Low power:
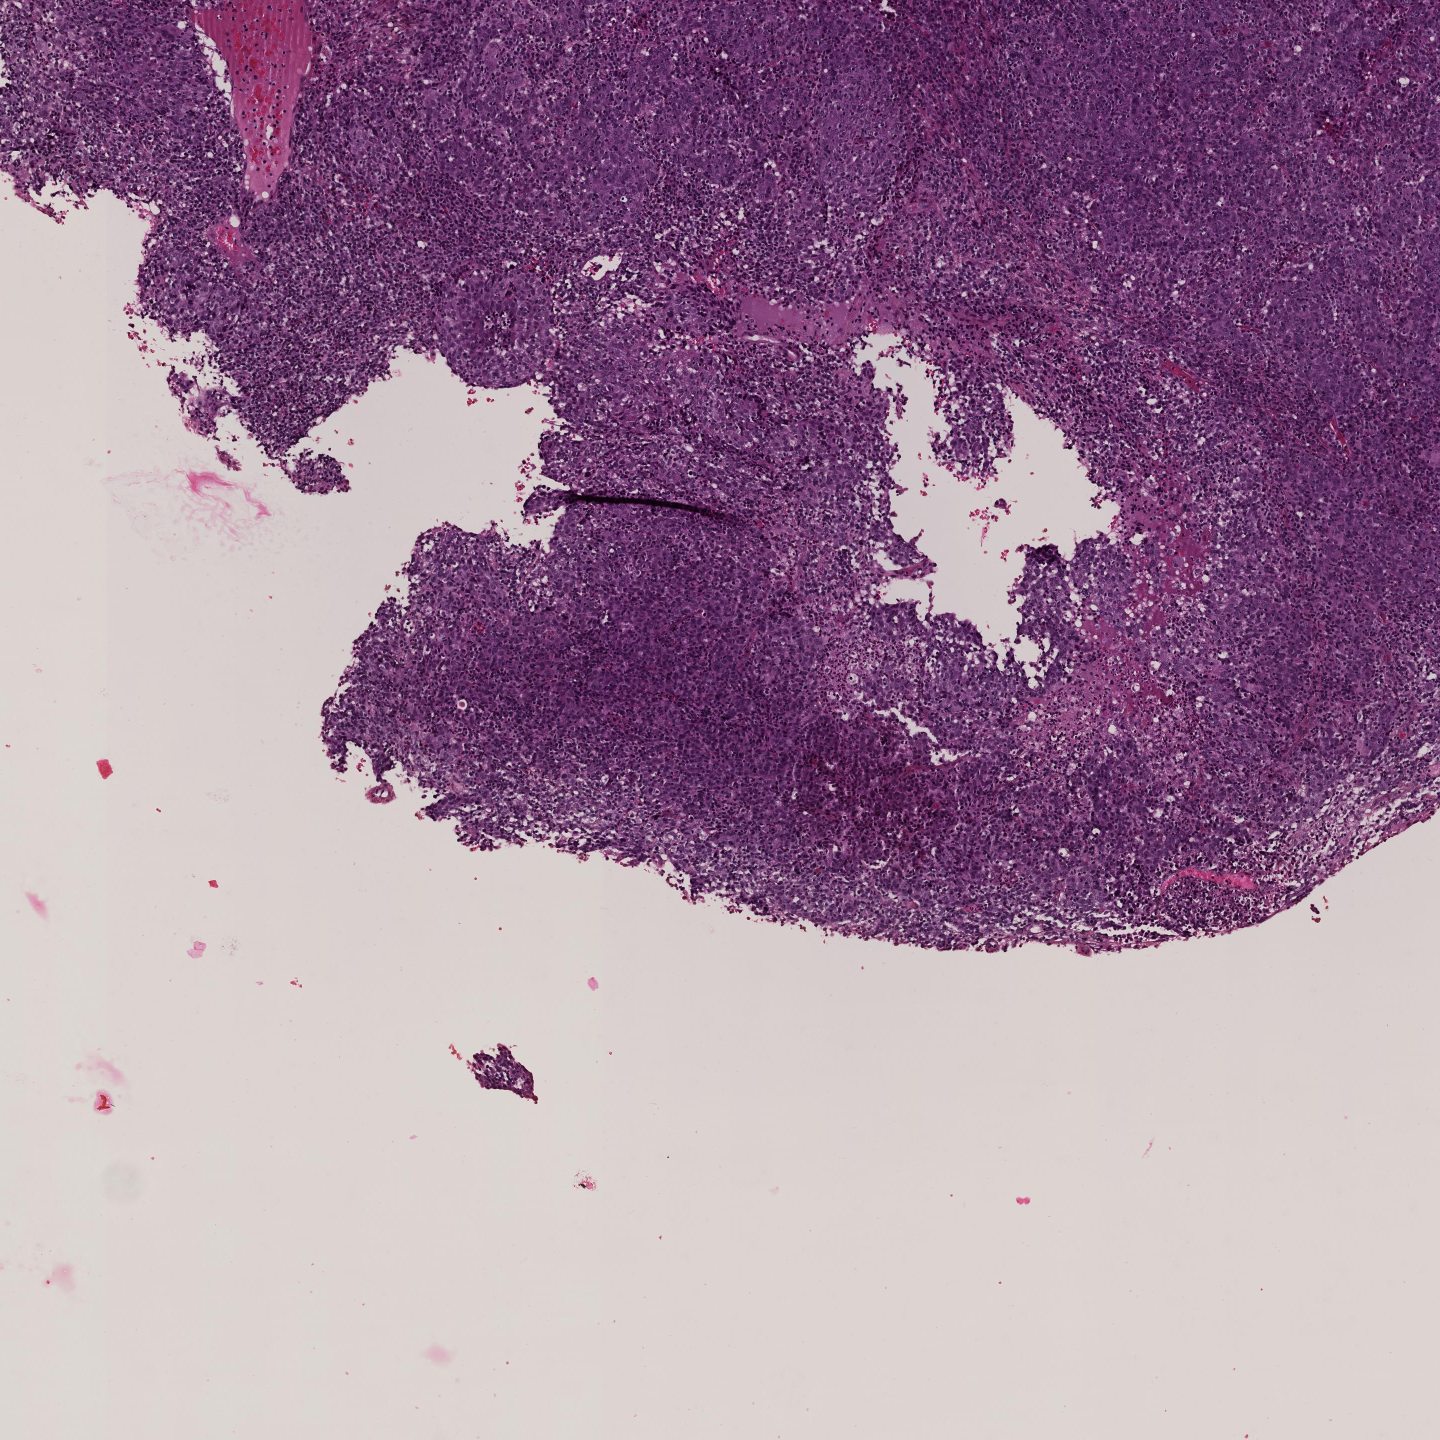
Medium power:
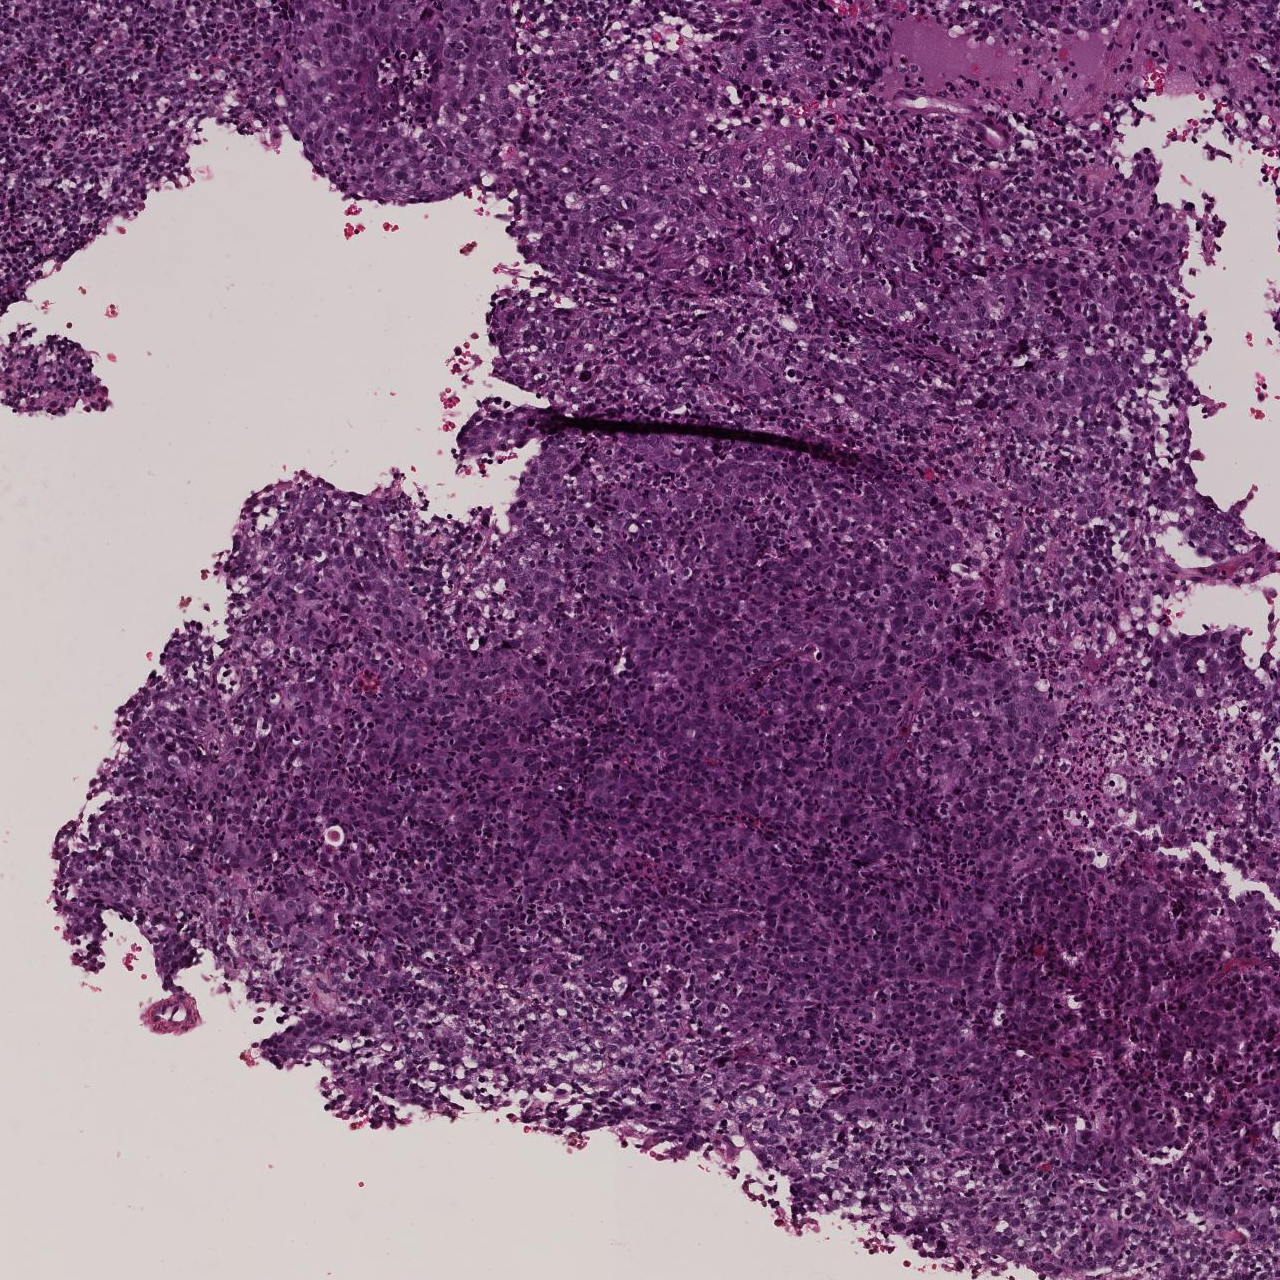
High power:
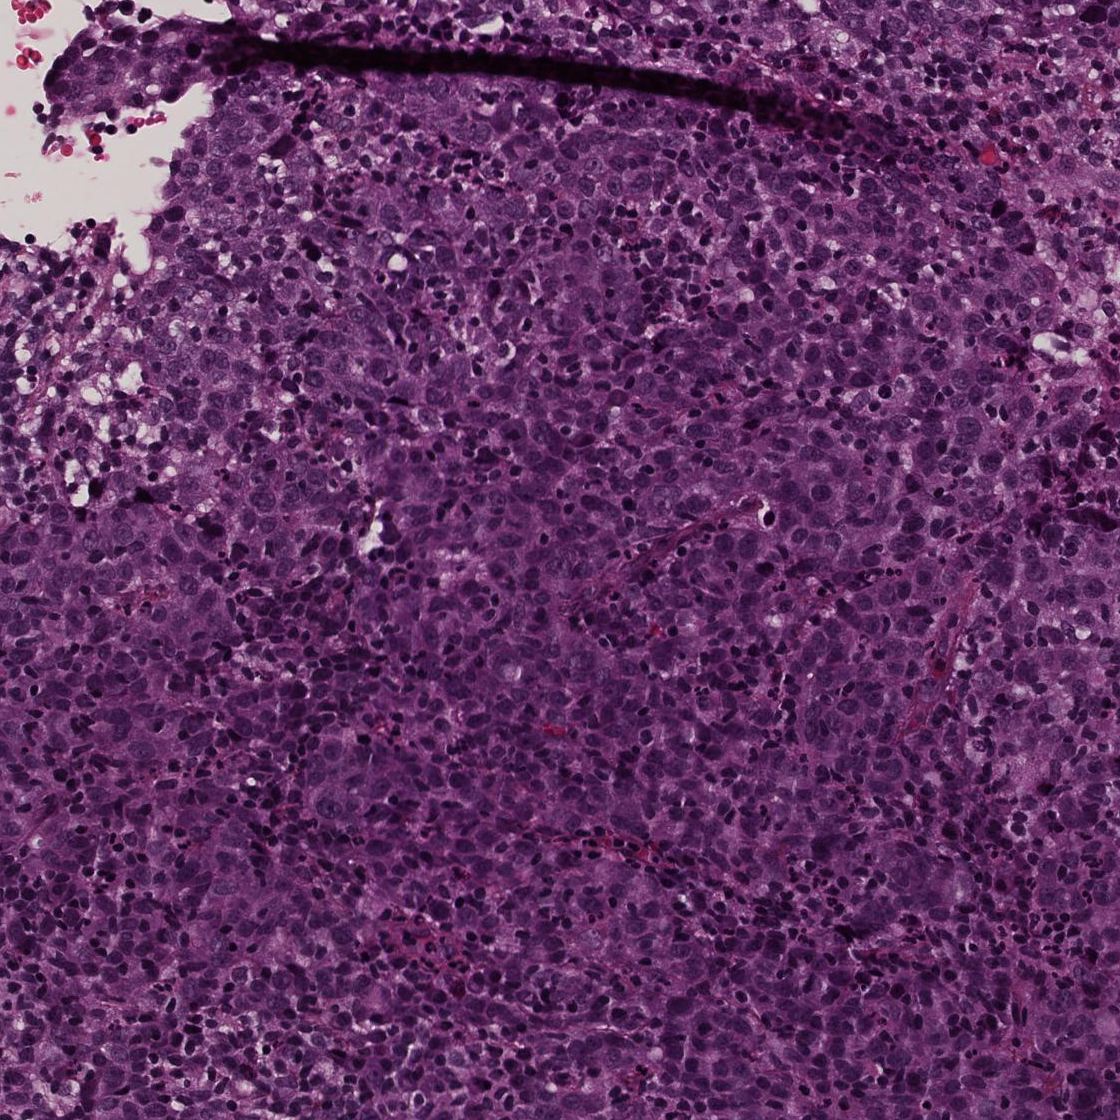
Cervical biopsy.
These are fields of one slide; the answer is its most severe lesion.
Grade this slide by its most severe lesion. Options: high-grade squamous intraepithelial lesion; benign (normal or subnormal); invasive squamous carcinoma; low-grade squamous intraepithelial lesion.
Invasive squamous carcinoma.